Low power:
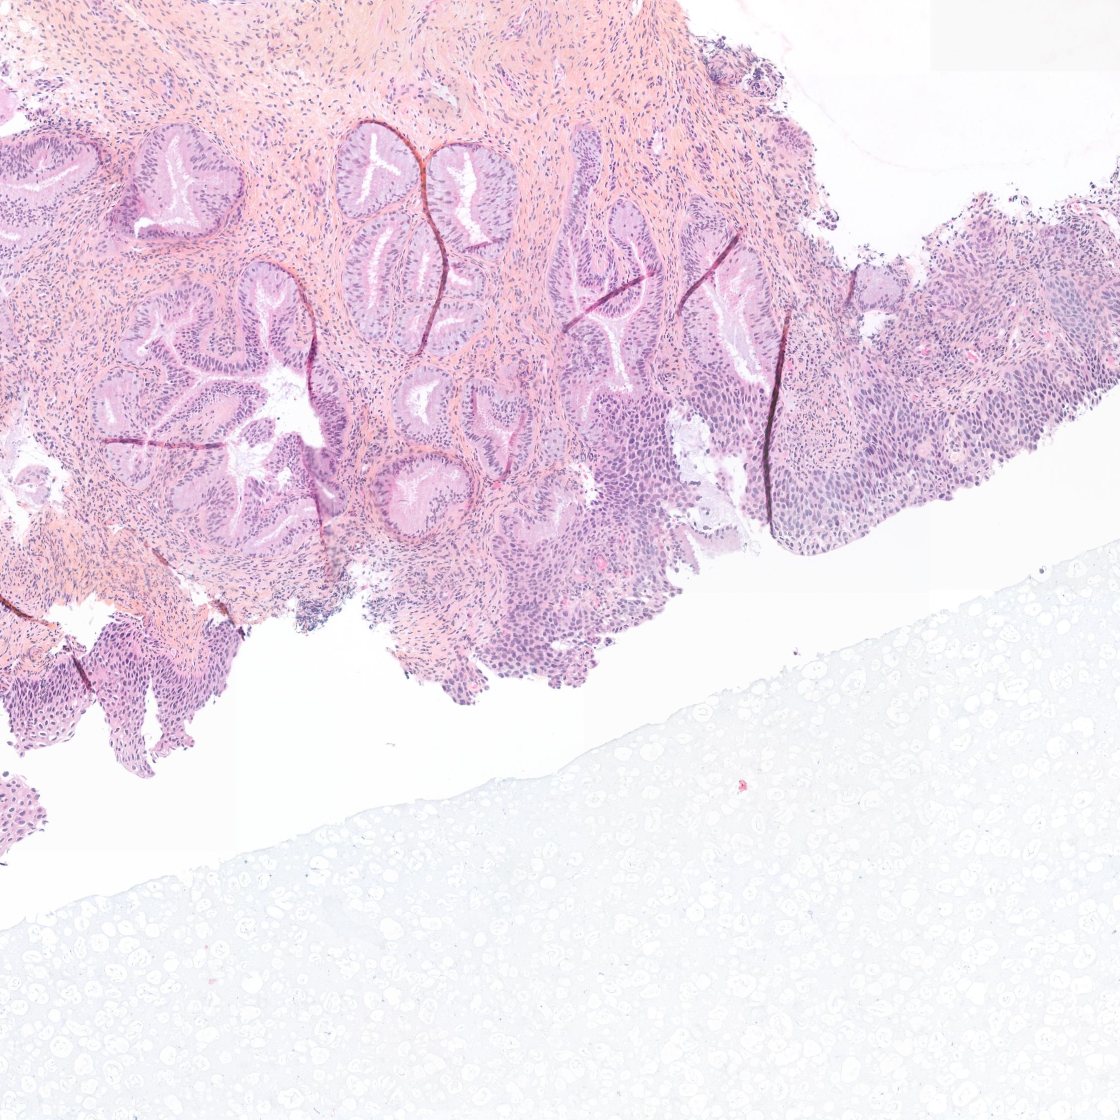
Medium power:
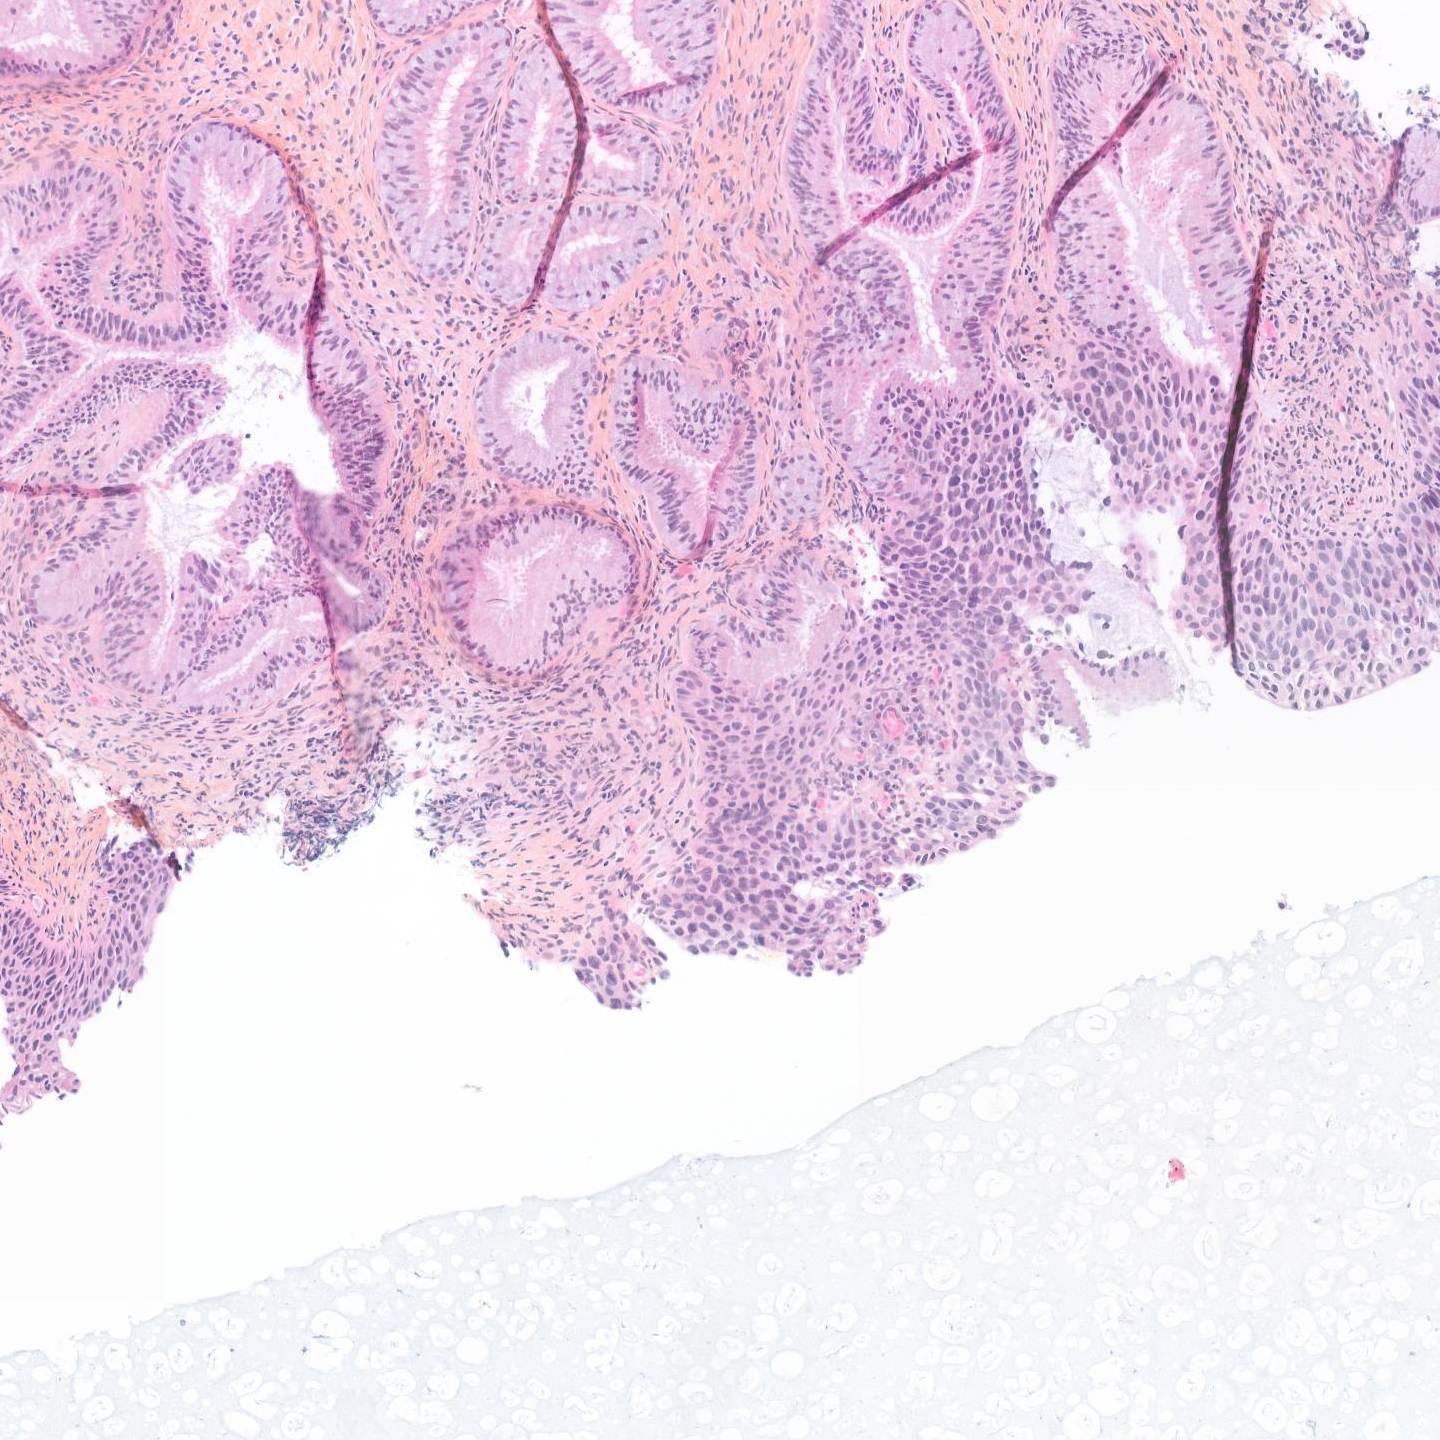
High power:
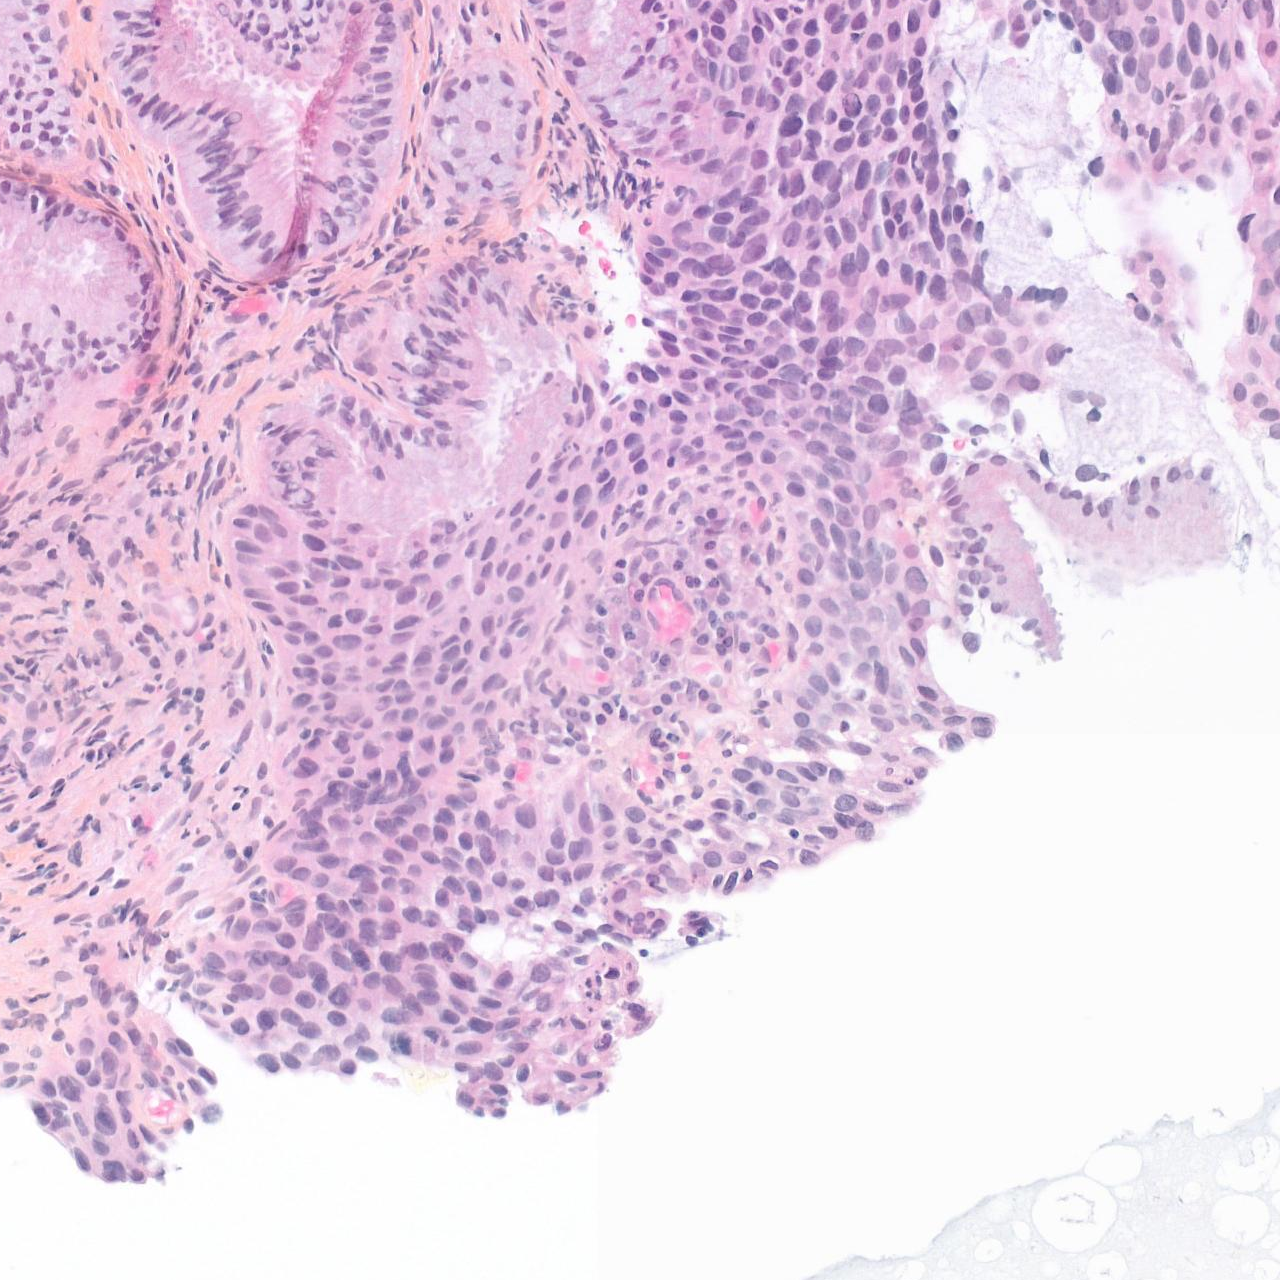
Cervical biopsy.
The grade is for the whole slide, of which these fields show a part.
High-grade squamous intraepithelial lesion.